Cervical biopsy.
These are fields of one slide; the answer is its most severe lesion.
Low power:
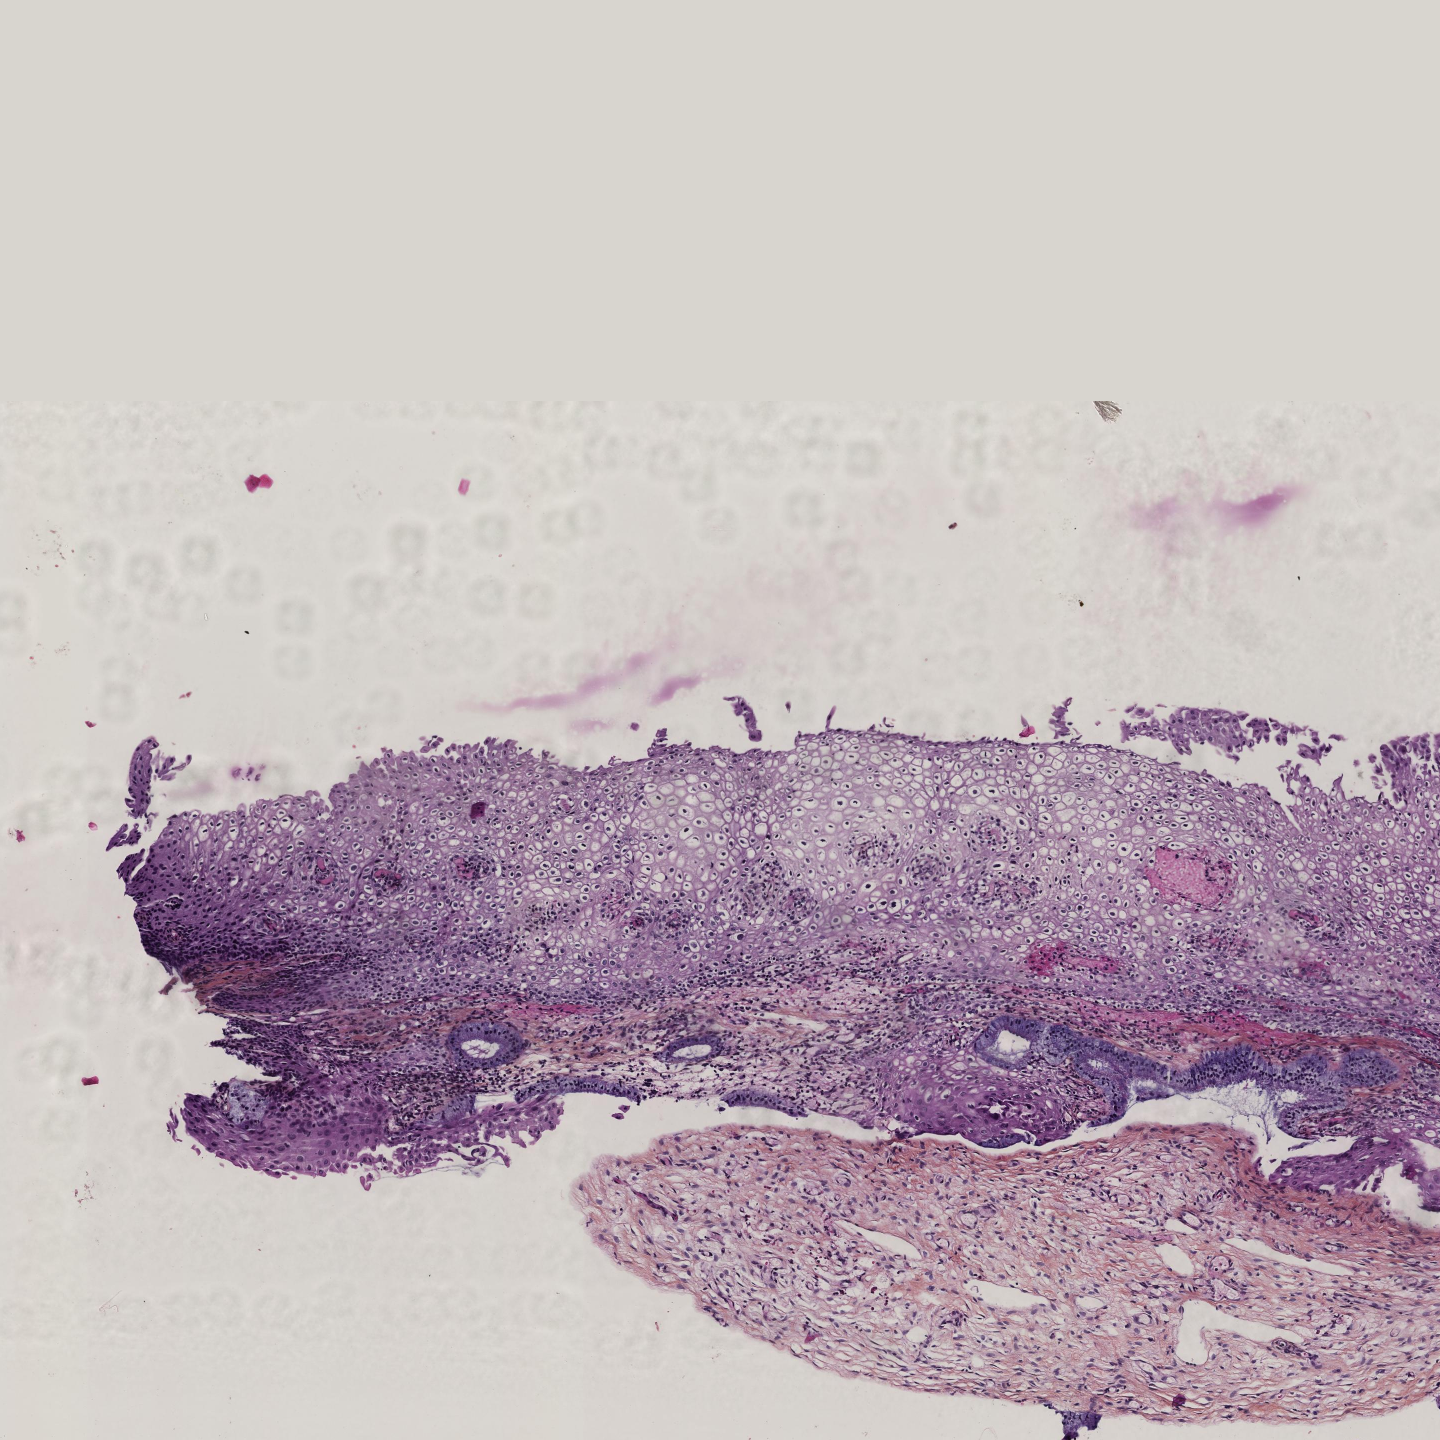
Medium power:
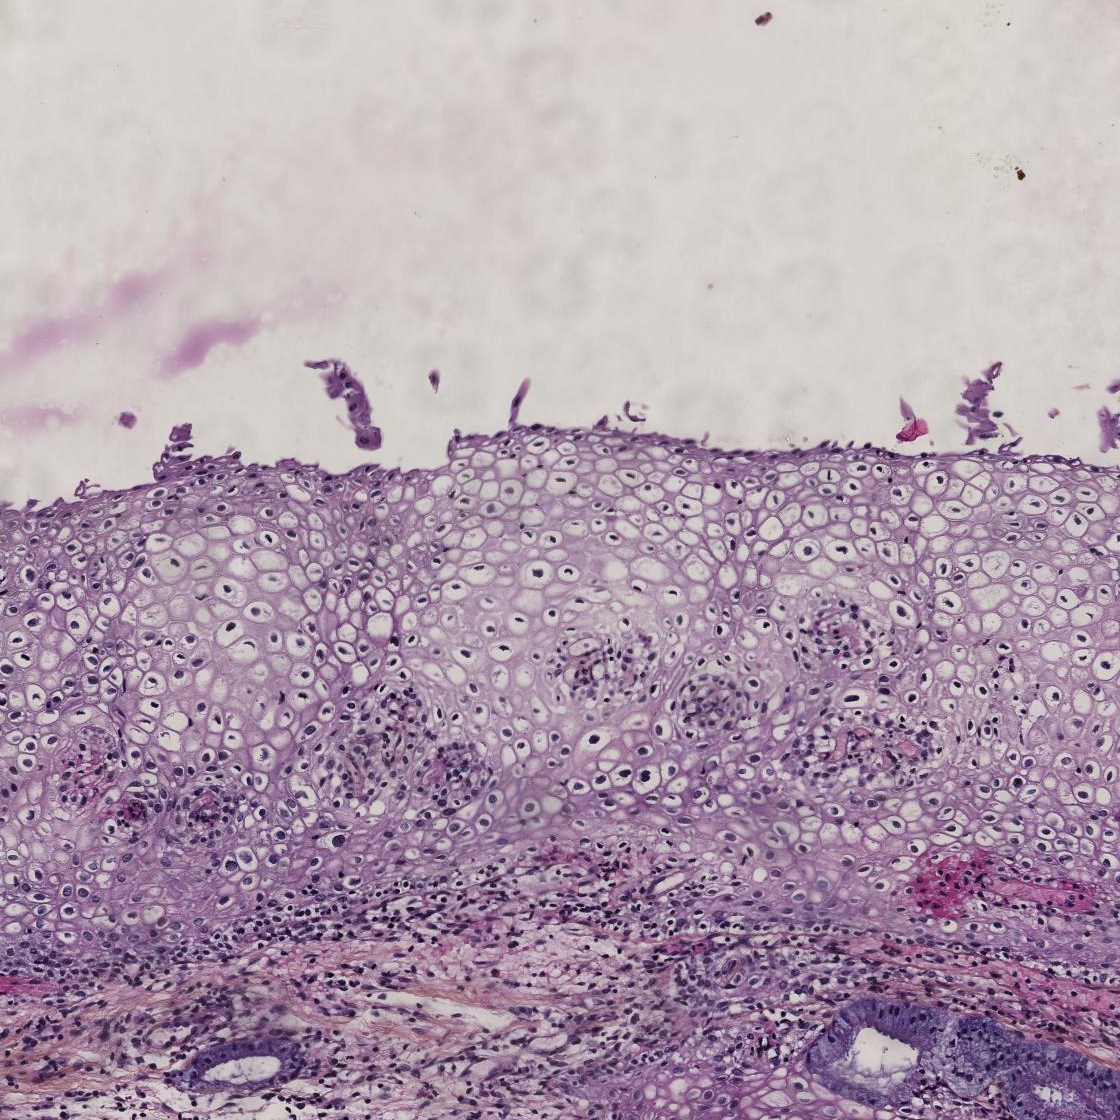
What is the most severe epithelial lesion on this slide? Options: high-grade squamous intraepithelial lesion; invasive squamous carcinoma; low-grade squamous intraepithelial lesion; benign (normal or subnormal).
Low-grade squamous intraepithelial lesion.